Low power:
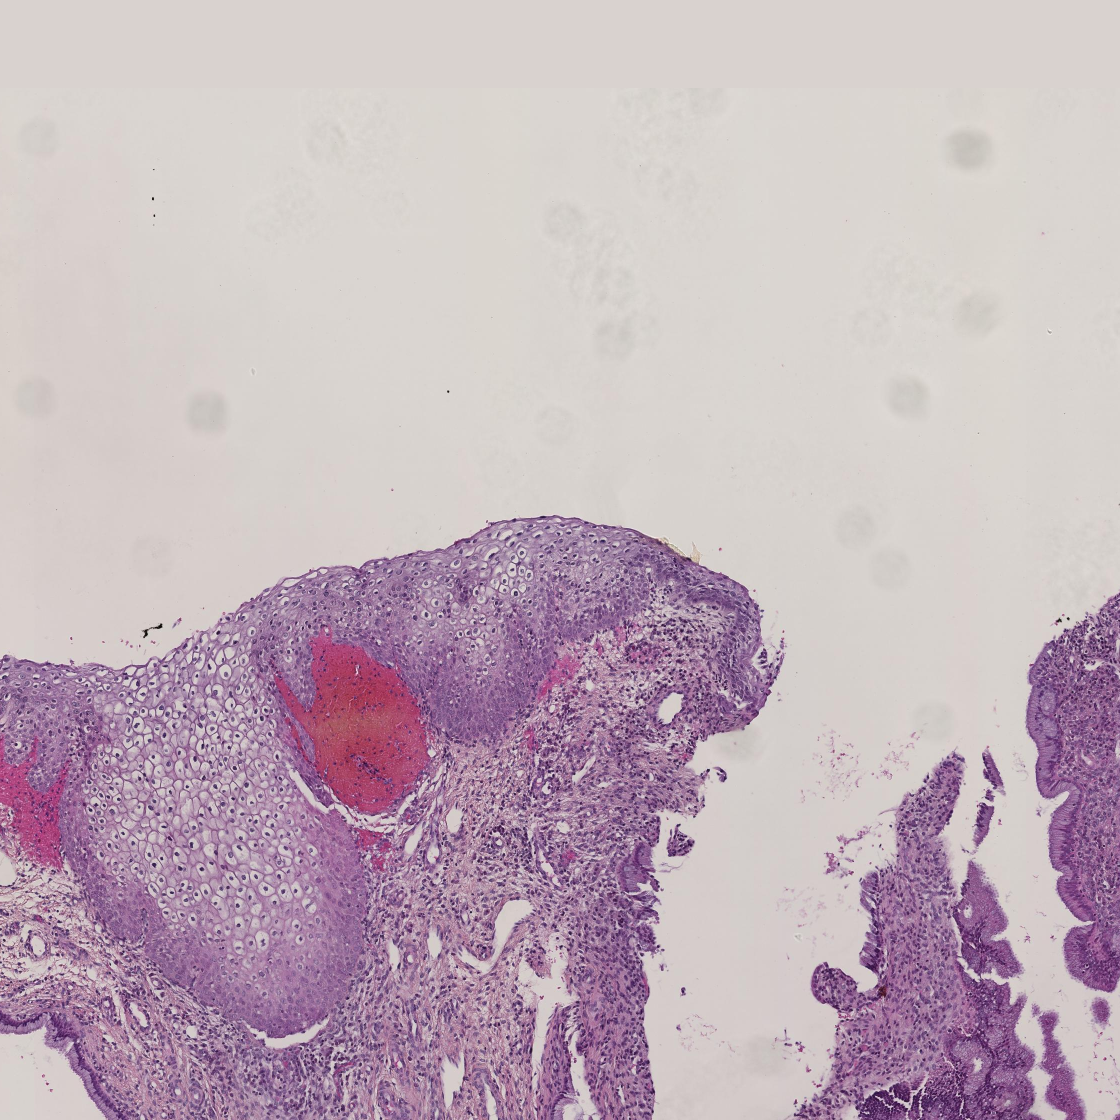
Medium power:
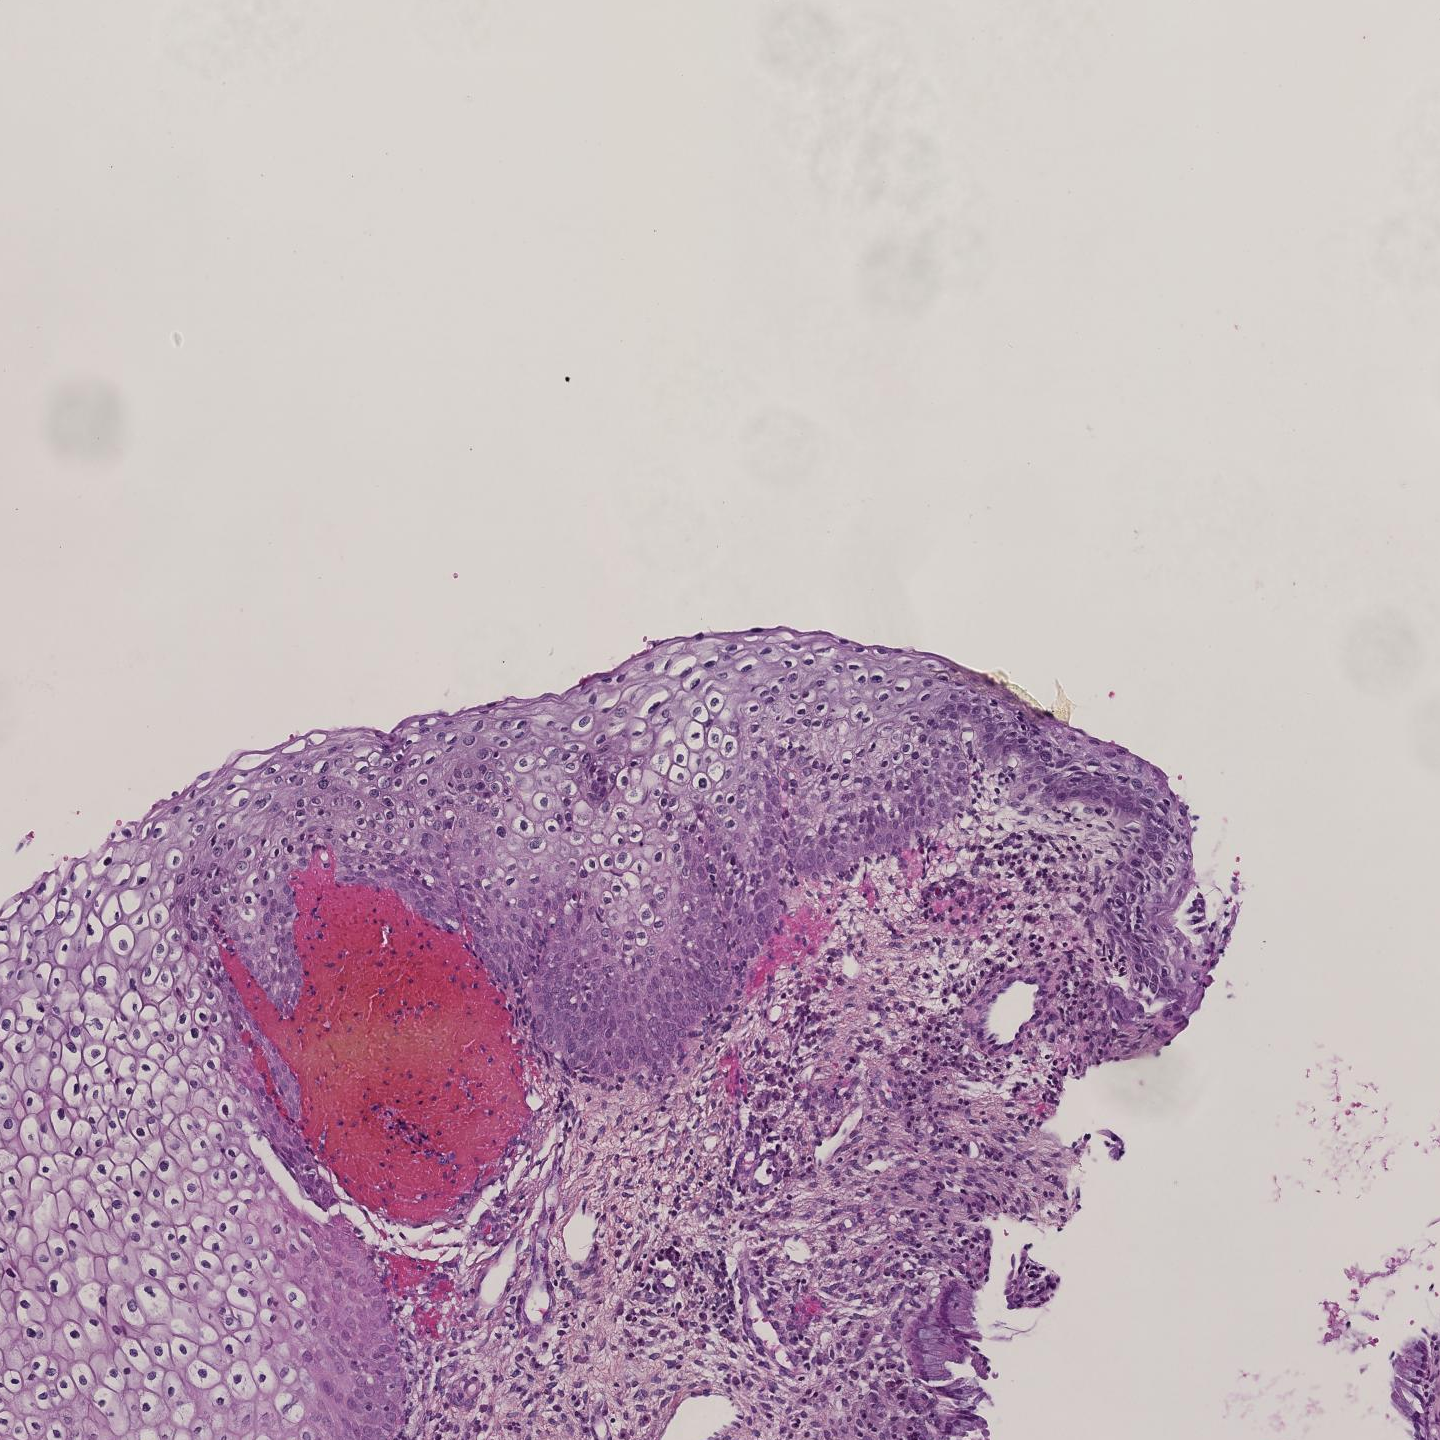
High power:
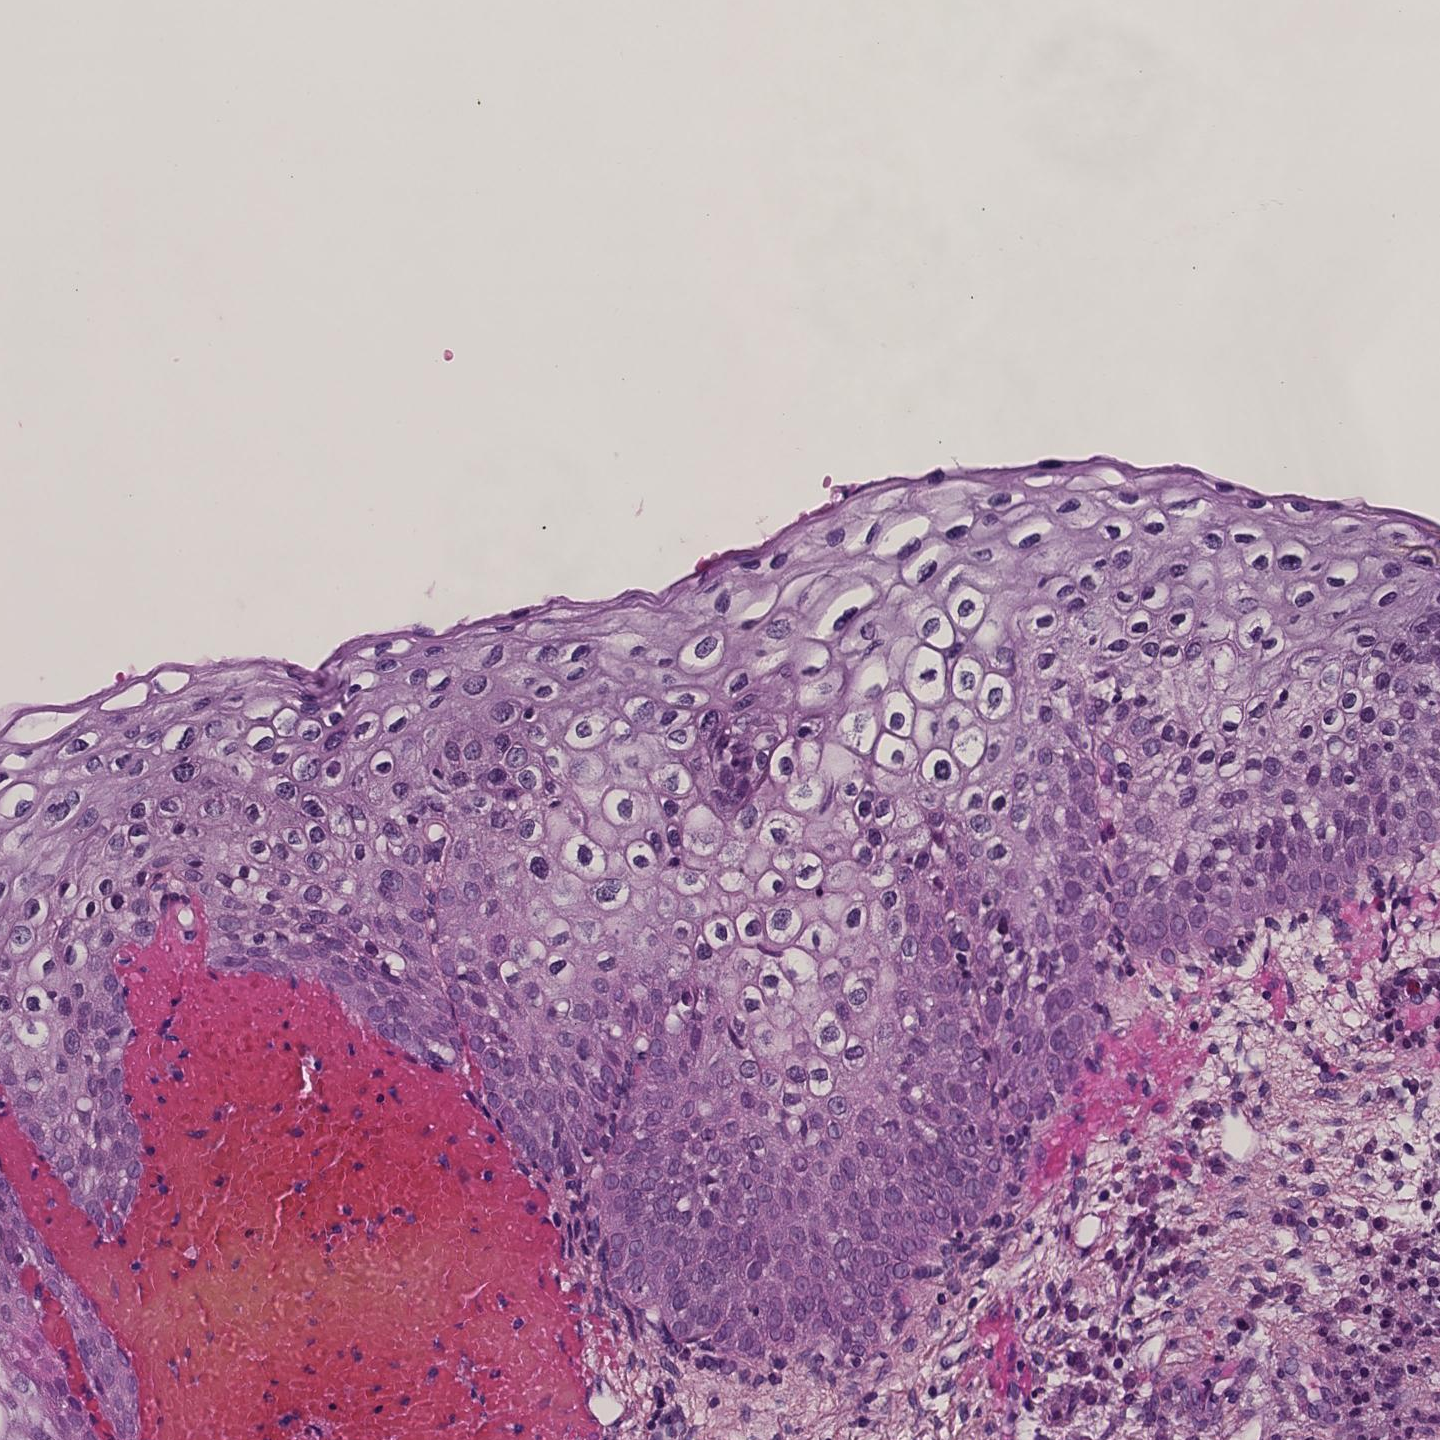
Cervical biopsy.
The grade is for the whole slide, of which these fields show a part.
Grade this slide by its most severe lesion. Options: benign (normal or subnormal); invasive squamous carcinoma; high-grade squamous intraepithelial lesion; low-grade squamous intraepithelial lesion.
Low-grade squamous intraepithelial lesion.